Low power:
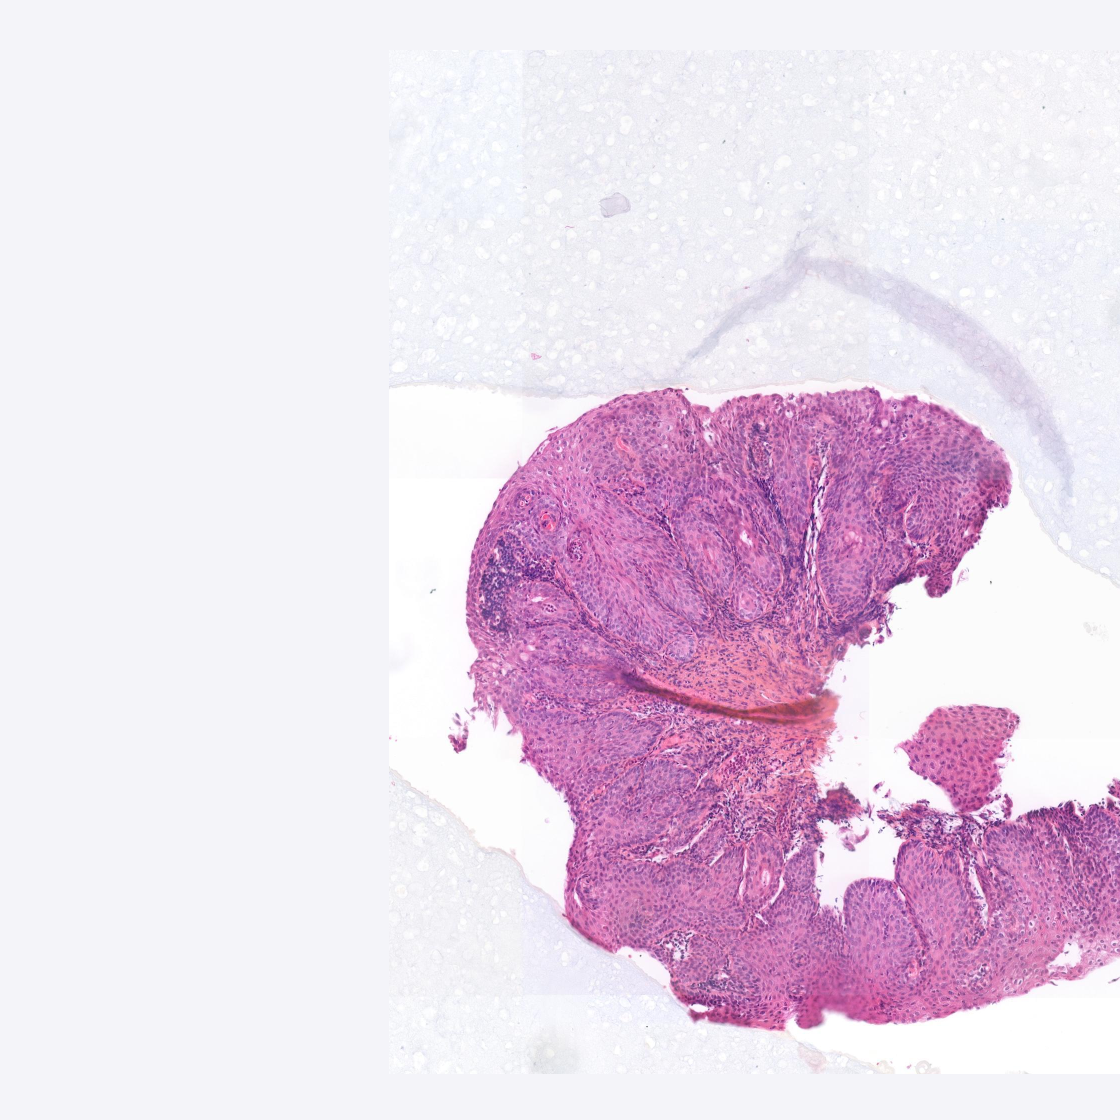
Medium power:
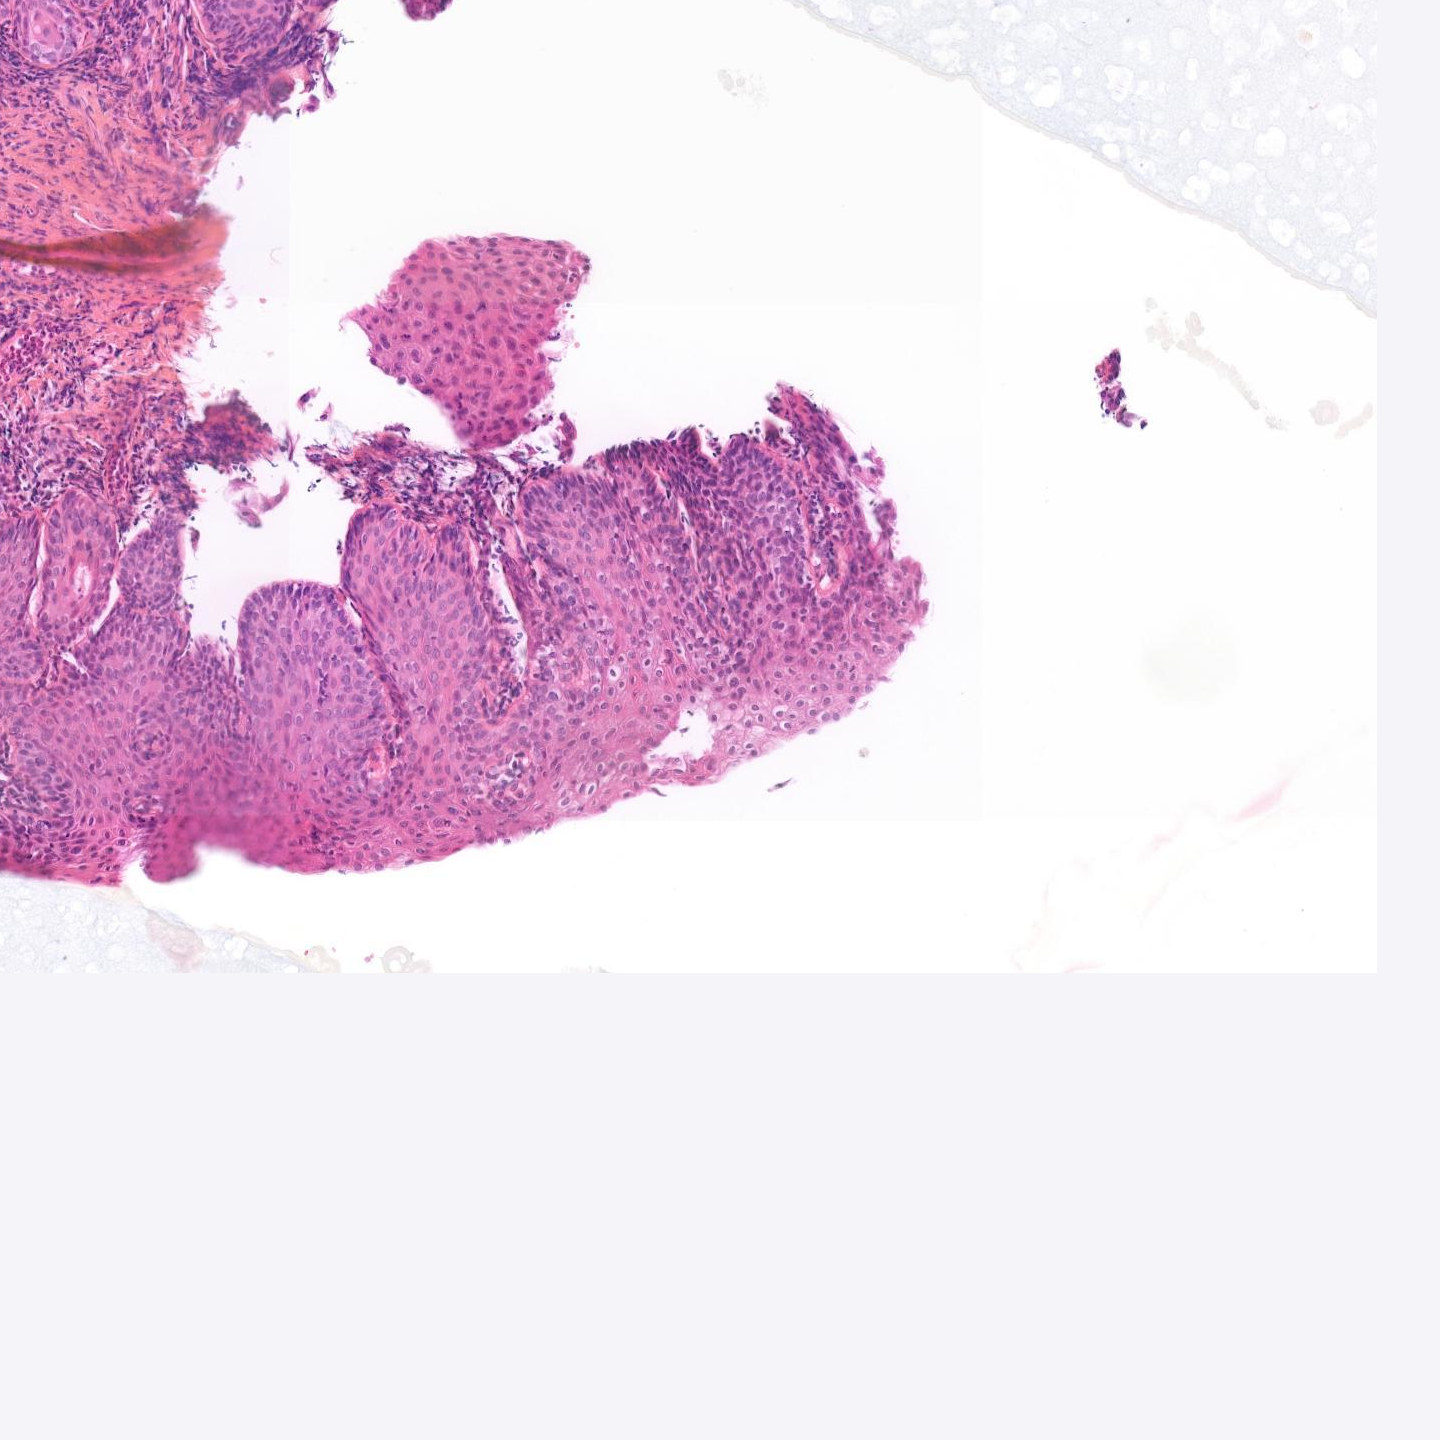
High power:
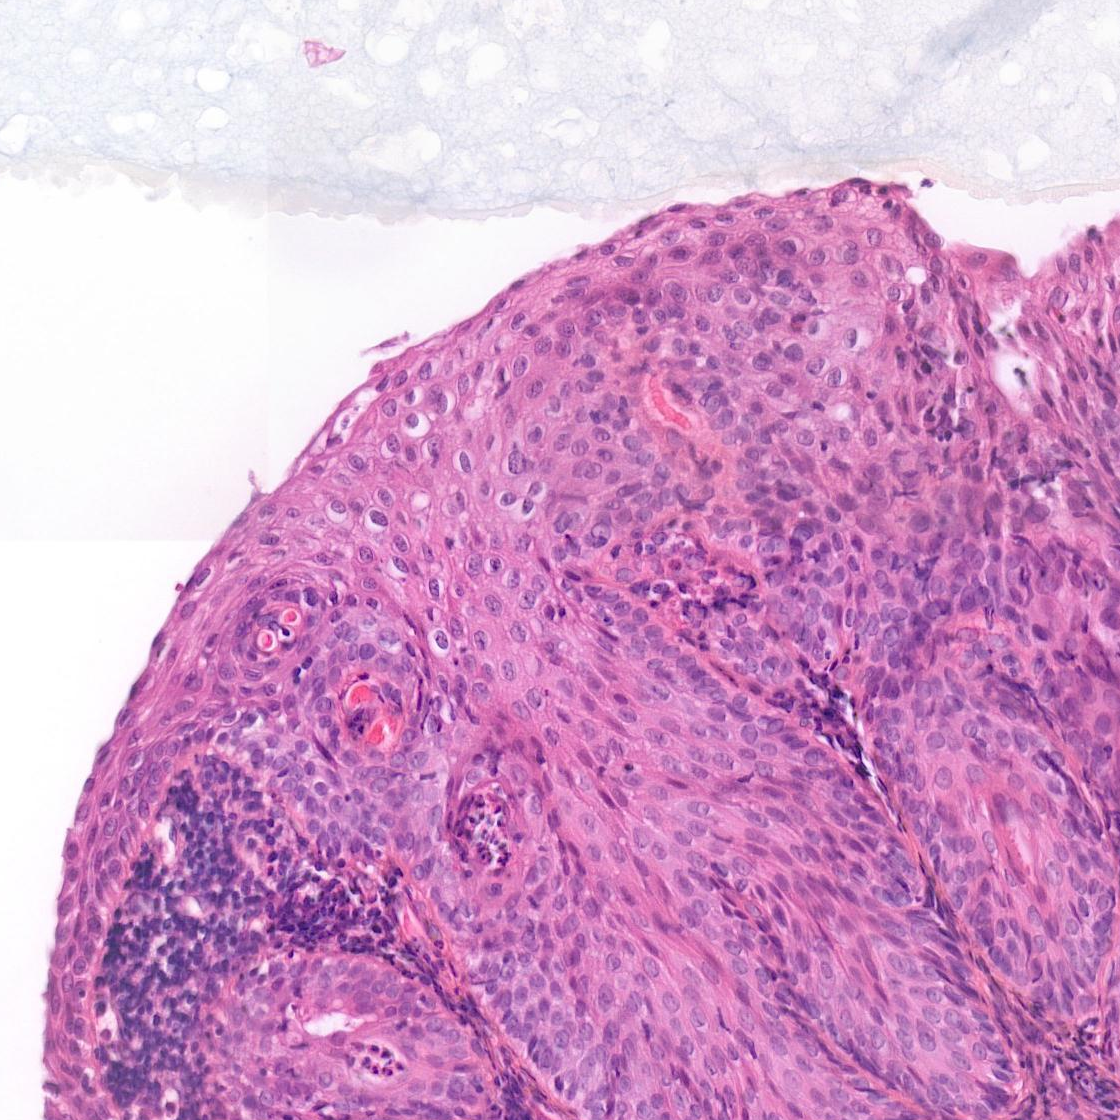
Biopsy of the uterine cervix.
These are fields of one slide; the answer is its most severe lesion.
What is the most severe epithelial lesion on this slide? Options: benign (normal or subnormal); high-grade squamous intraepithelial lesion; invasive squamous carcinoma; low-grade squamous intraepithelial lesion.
Low-grade squamous intraepithelial lesion.